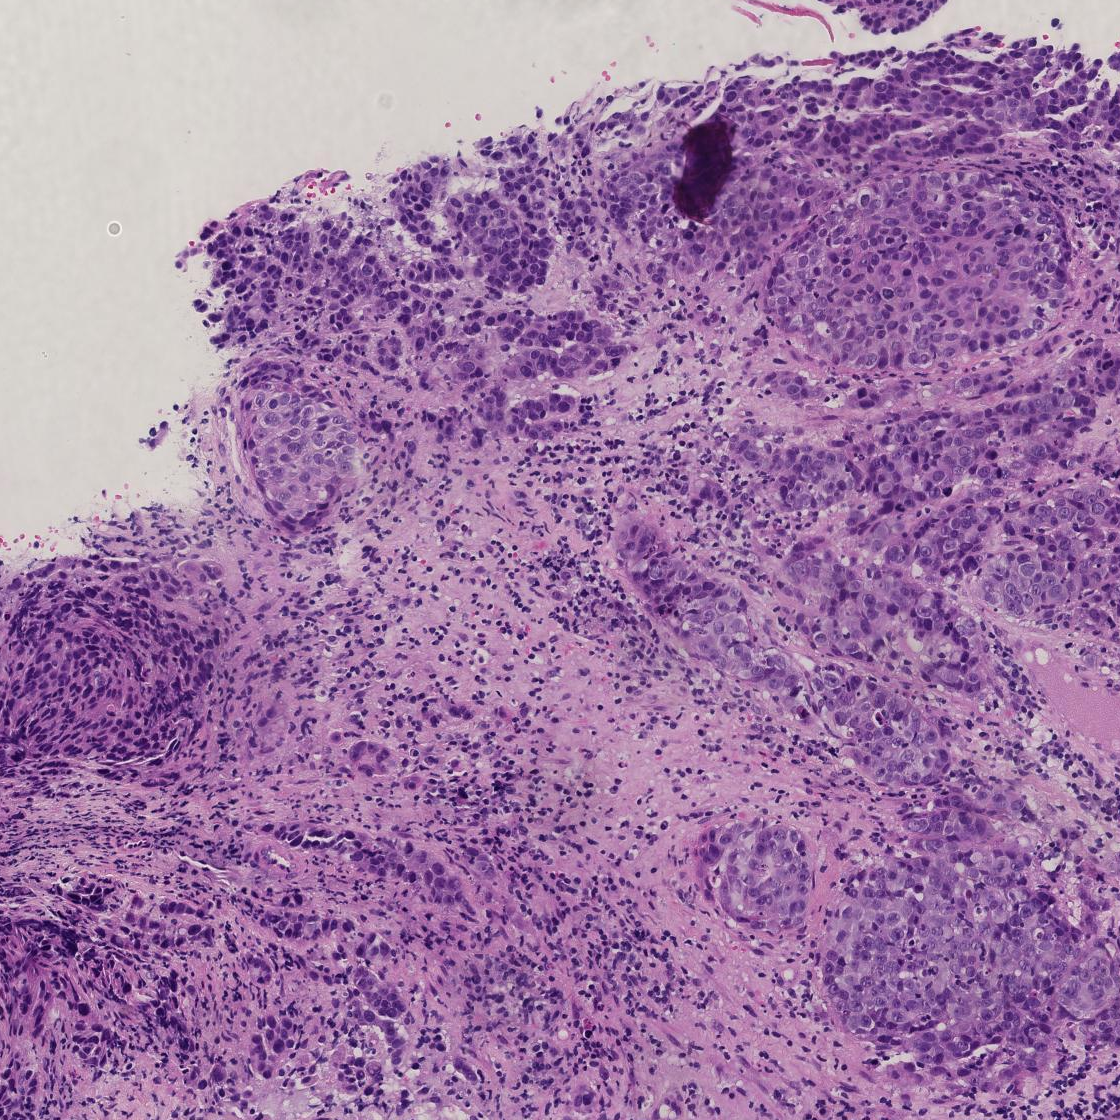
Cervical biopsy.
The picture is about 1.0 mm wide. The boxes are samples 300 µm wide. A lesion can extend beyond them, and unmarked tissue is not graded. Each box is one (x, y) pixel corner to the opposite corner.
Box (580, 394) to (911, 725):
Invasive cancer (squamous carcinoma).
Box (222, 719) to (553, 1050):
Invasive cancer (squamous carcinoma).
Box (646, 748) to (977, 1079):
Invasive cancer (squamous carcinoma).